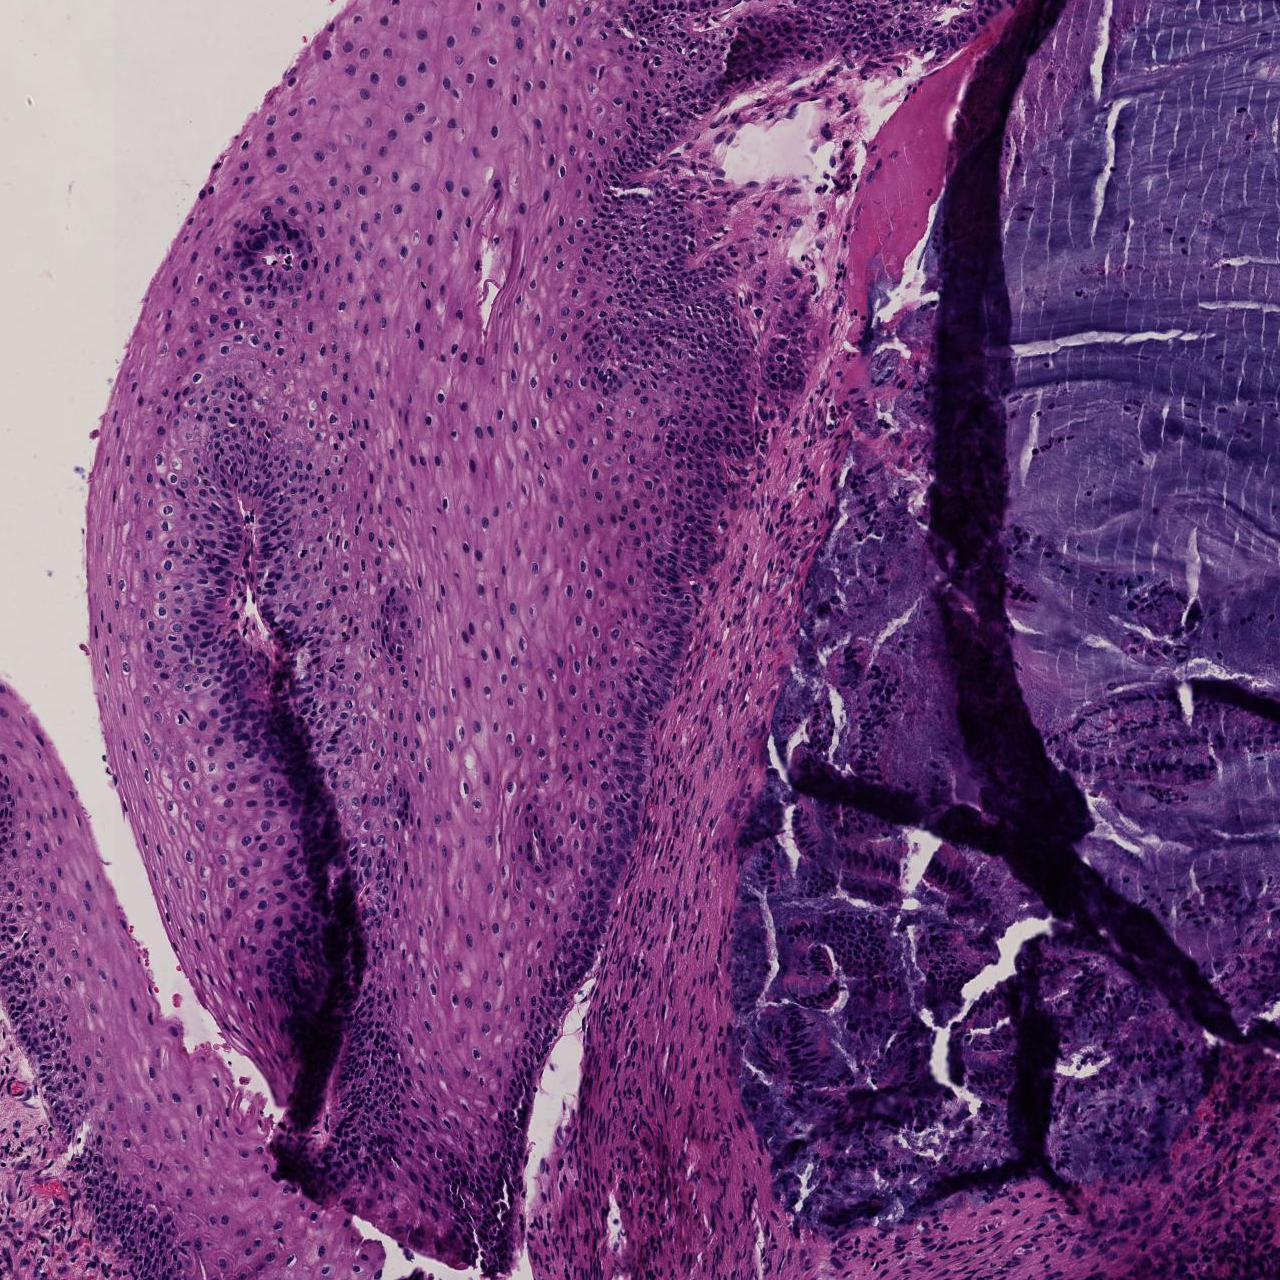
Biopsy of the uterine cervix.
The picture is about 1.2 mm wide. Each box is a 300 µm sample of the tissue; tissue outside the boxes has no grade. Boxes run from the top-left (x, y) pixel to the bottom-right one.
Benign (normal or subnormal): (523, 460) to (855, 791)